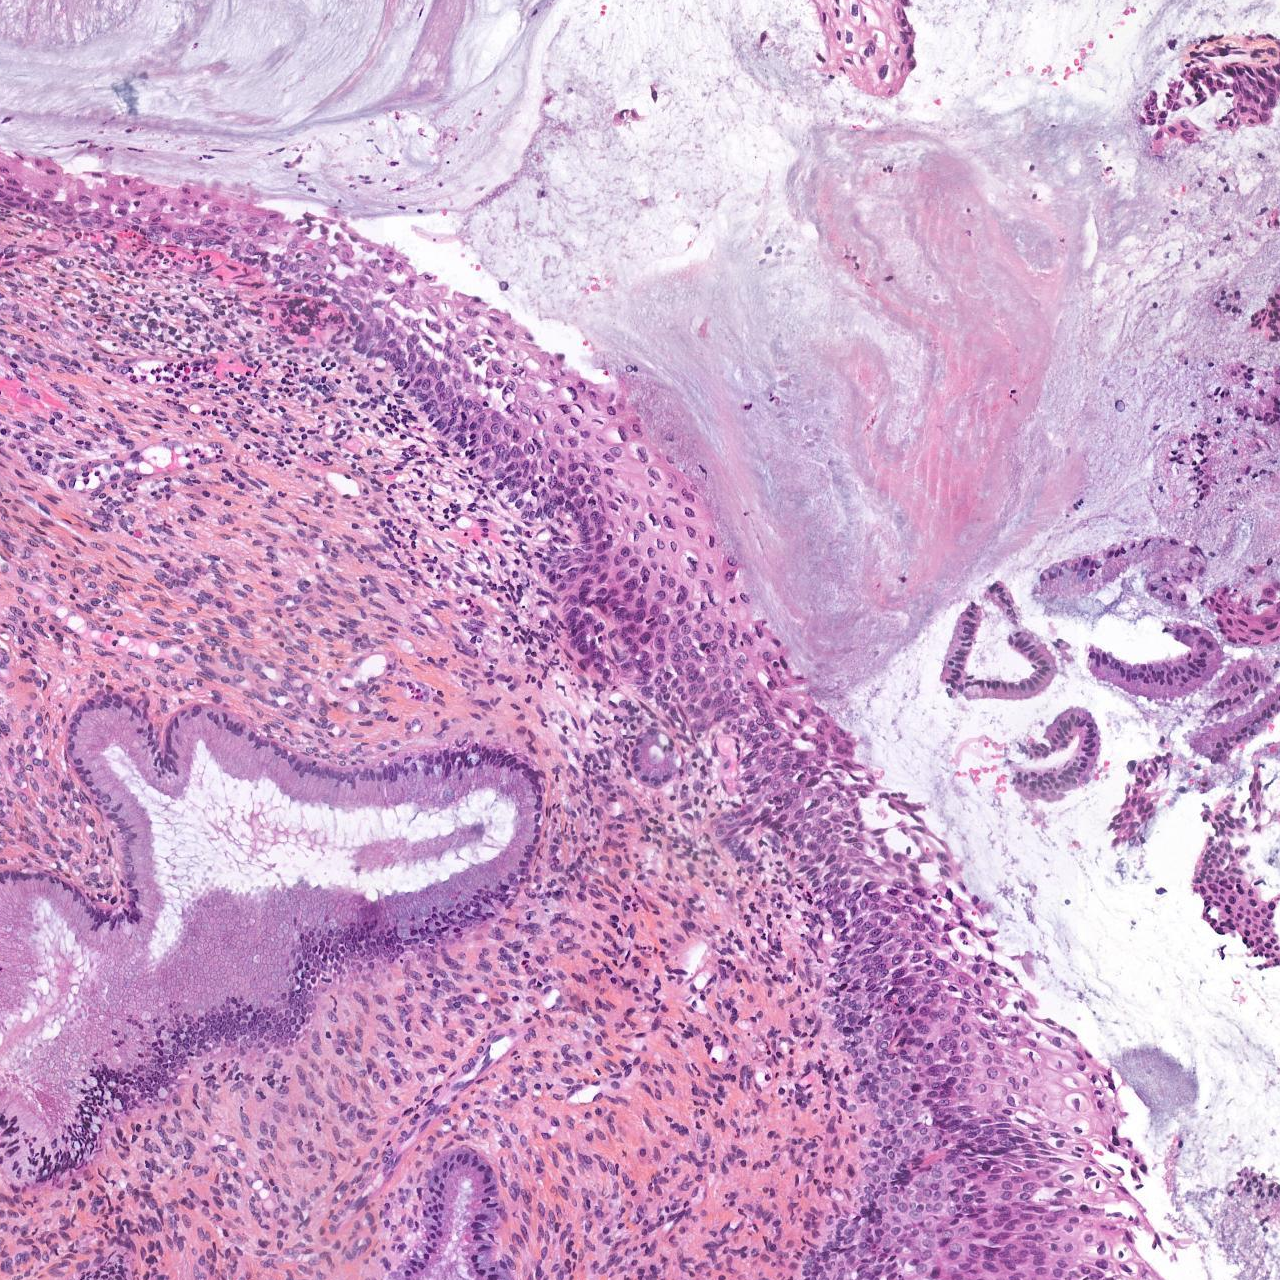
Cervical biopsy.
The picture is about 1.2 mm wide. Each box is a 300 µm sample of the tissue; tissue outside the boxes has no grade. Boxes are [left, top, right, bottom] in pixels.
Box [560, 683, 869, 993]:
HSIL (high-grade squamous intraepithelial lesion).